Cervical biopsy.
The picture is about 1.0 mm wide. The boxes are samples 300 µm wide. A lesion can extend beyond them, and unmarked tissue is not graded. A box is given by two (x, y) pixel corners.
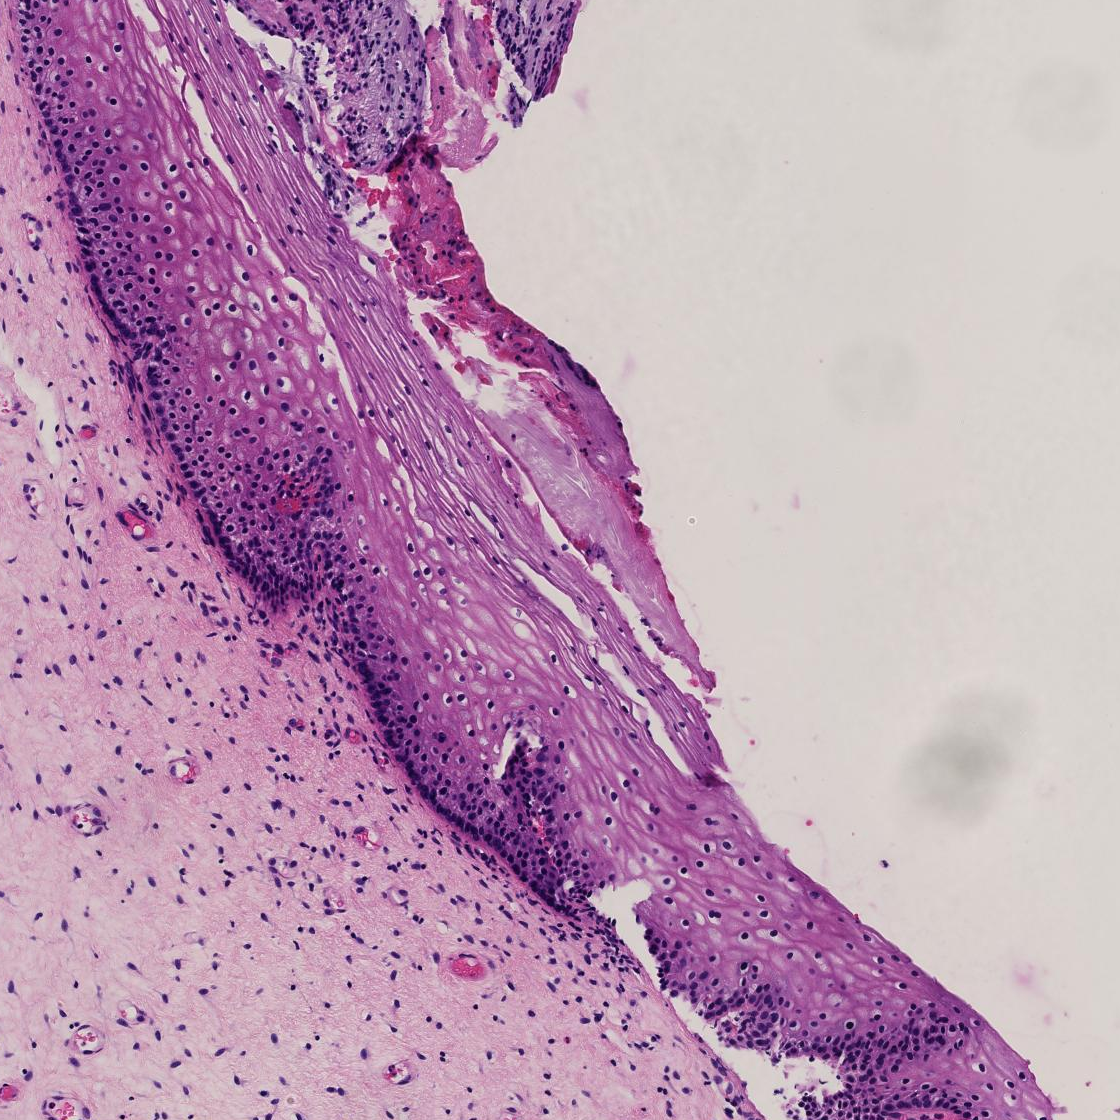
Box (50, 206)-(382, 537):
Benign.
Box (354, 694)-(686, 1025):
Benign.